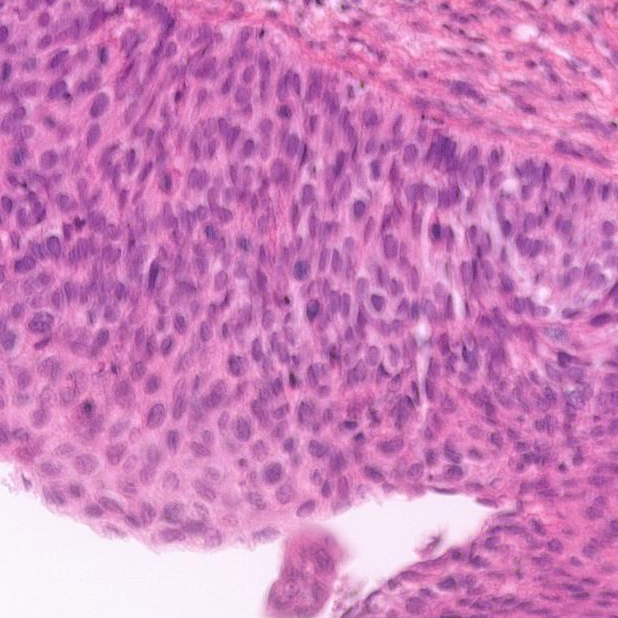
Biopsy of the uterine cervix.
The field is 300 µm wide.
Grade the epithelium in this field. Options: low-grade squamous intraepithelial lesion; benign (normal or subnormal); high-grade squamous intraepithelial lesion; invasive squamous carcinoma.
High-grade squamous intraepithelial lesion.